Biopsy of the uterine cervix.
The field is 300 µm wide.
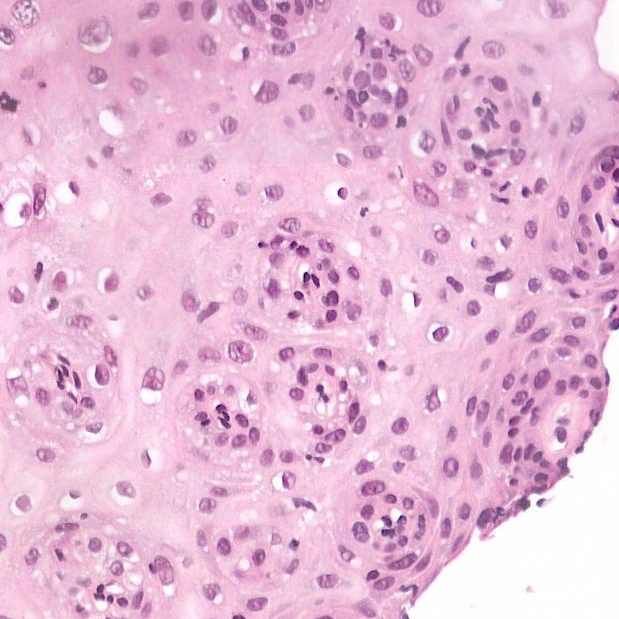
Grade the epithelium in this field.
Benign (normal or subnormal).